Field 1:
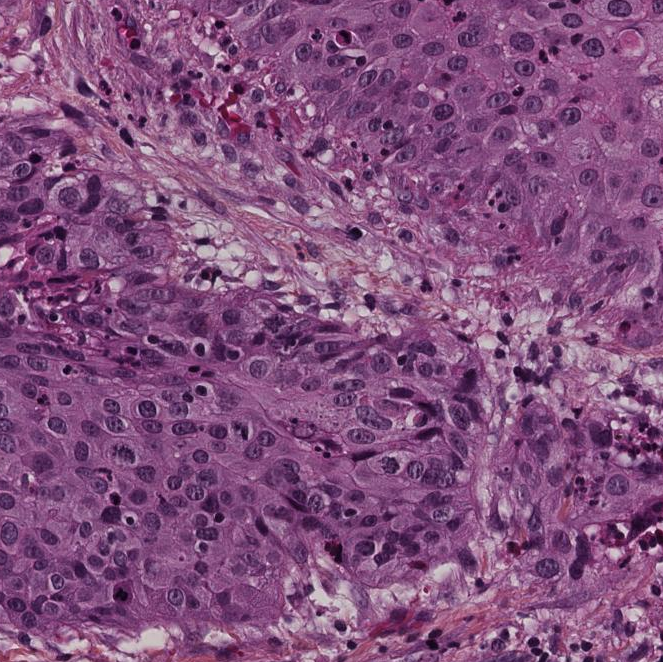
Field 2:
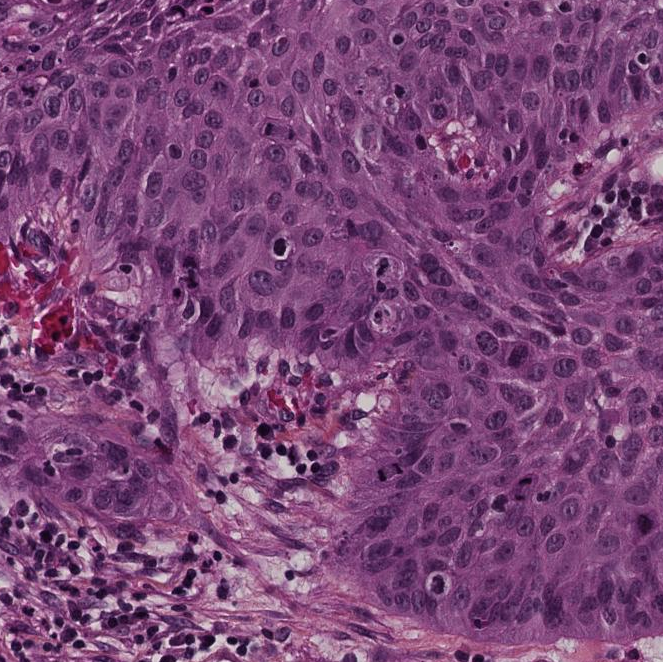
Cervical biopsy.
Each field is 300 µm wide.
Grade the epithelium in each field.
Field 1: invasive cancer (squamous carcinoma).
Field 2: invasive cancer (squamous carcinoma).